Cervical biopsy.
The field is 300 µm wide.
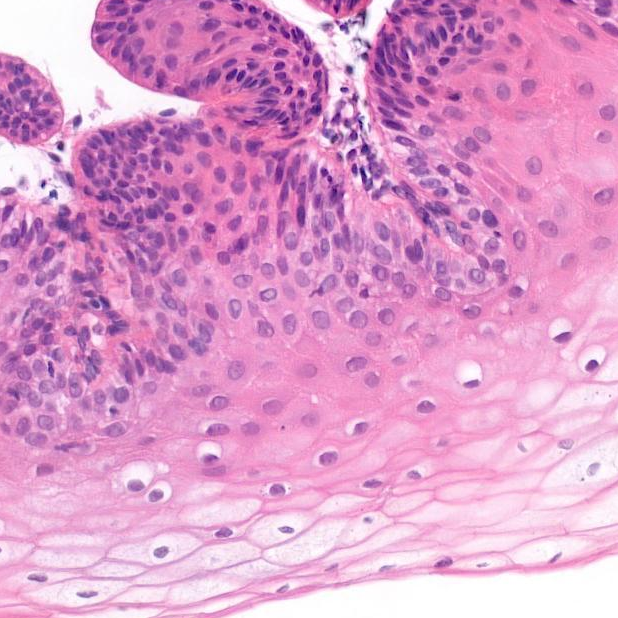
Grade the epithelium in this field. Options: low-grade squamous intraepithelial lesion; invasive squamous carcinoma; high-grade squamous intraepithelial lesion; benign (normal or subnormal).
Benign (normal or subnormal).